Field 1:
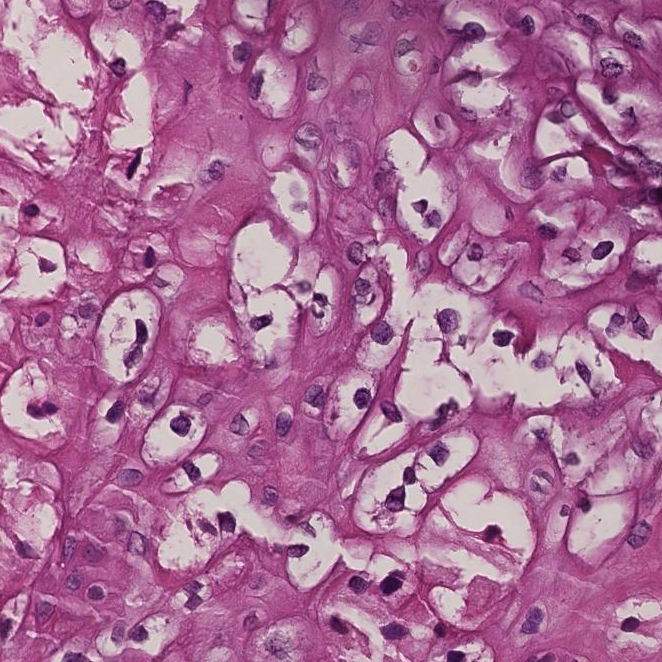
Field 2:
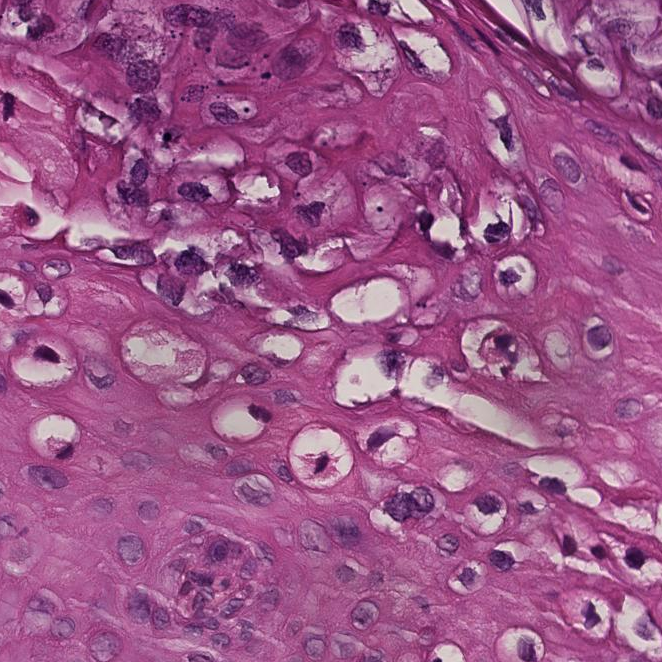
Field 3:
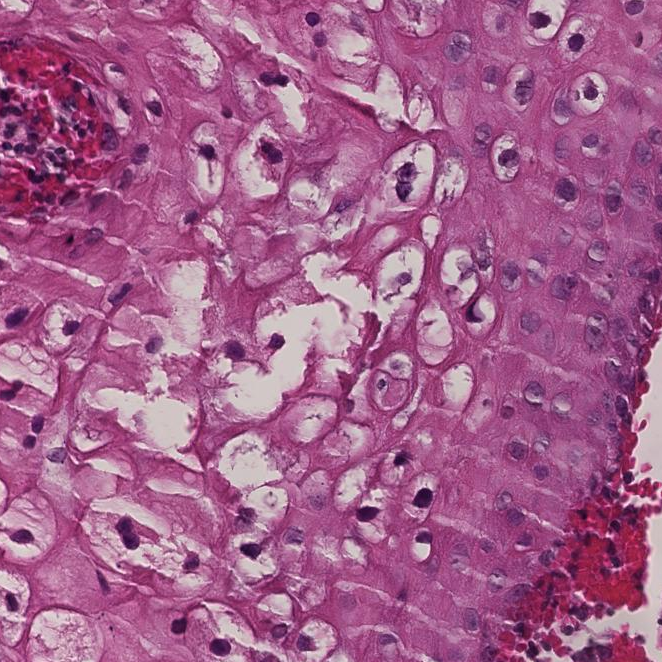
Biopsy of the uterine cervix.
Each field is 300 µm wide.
Field 1: LSIL (low-grade squamous intraepithelial lesion).
Field 2: LSIL (low-grade squamous intraepithelial lesion).
Field 3: LSIL (low-grade squamous intraepithelial lesion).